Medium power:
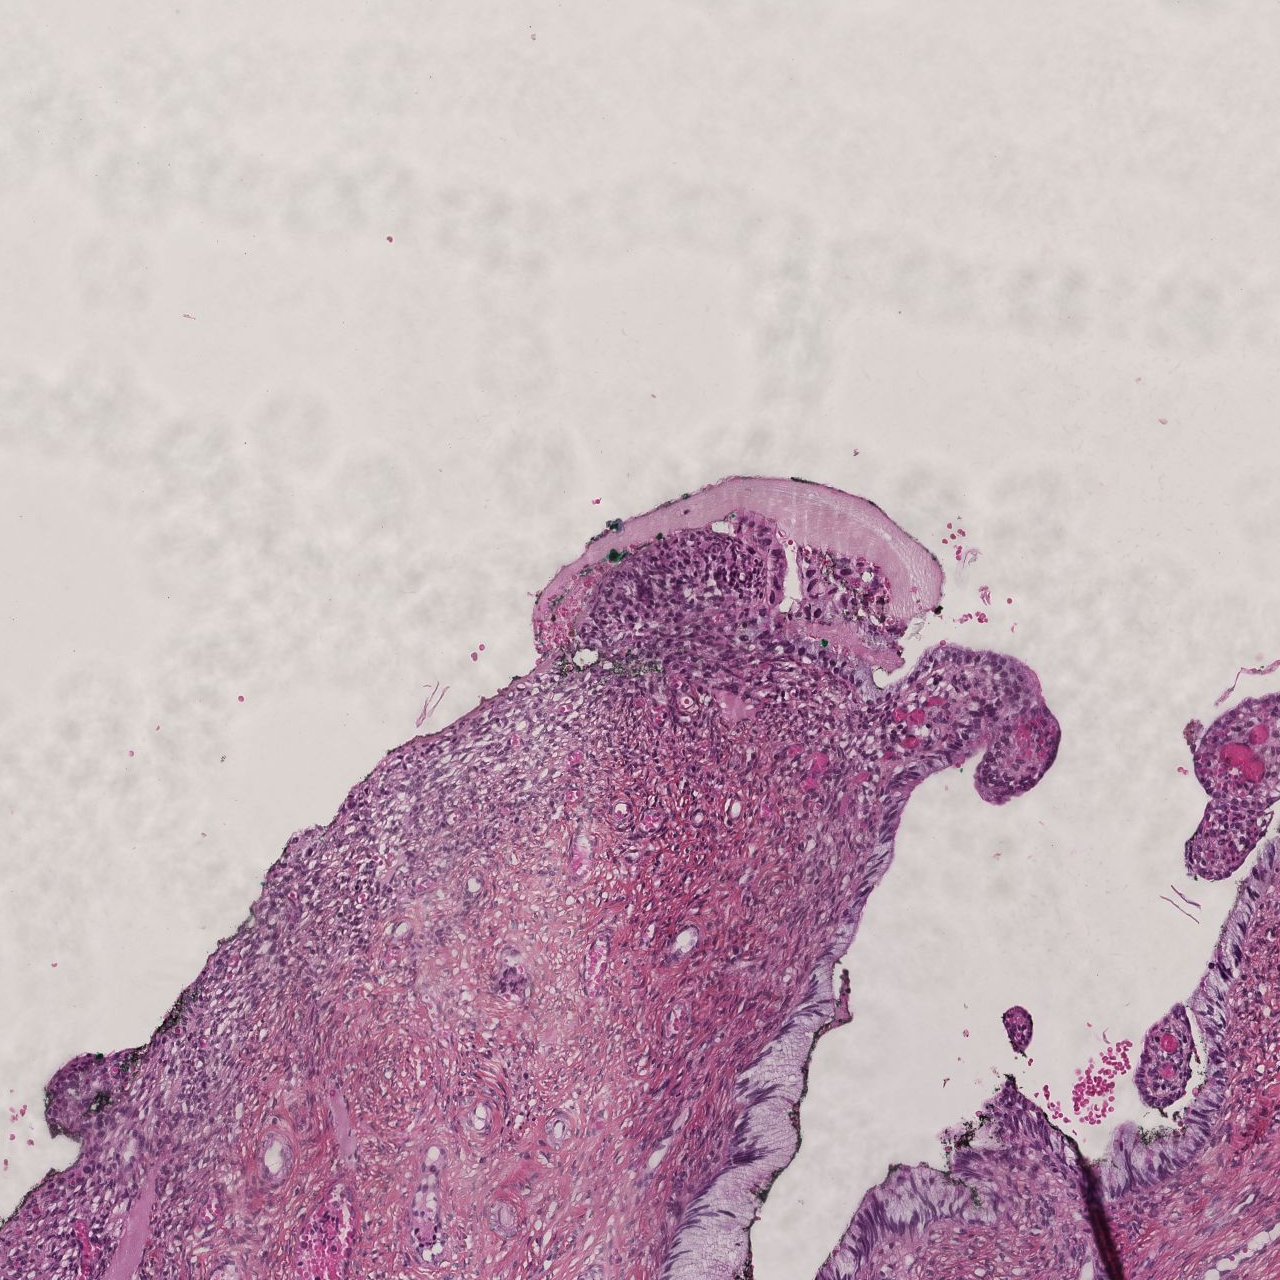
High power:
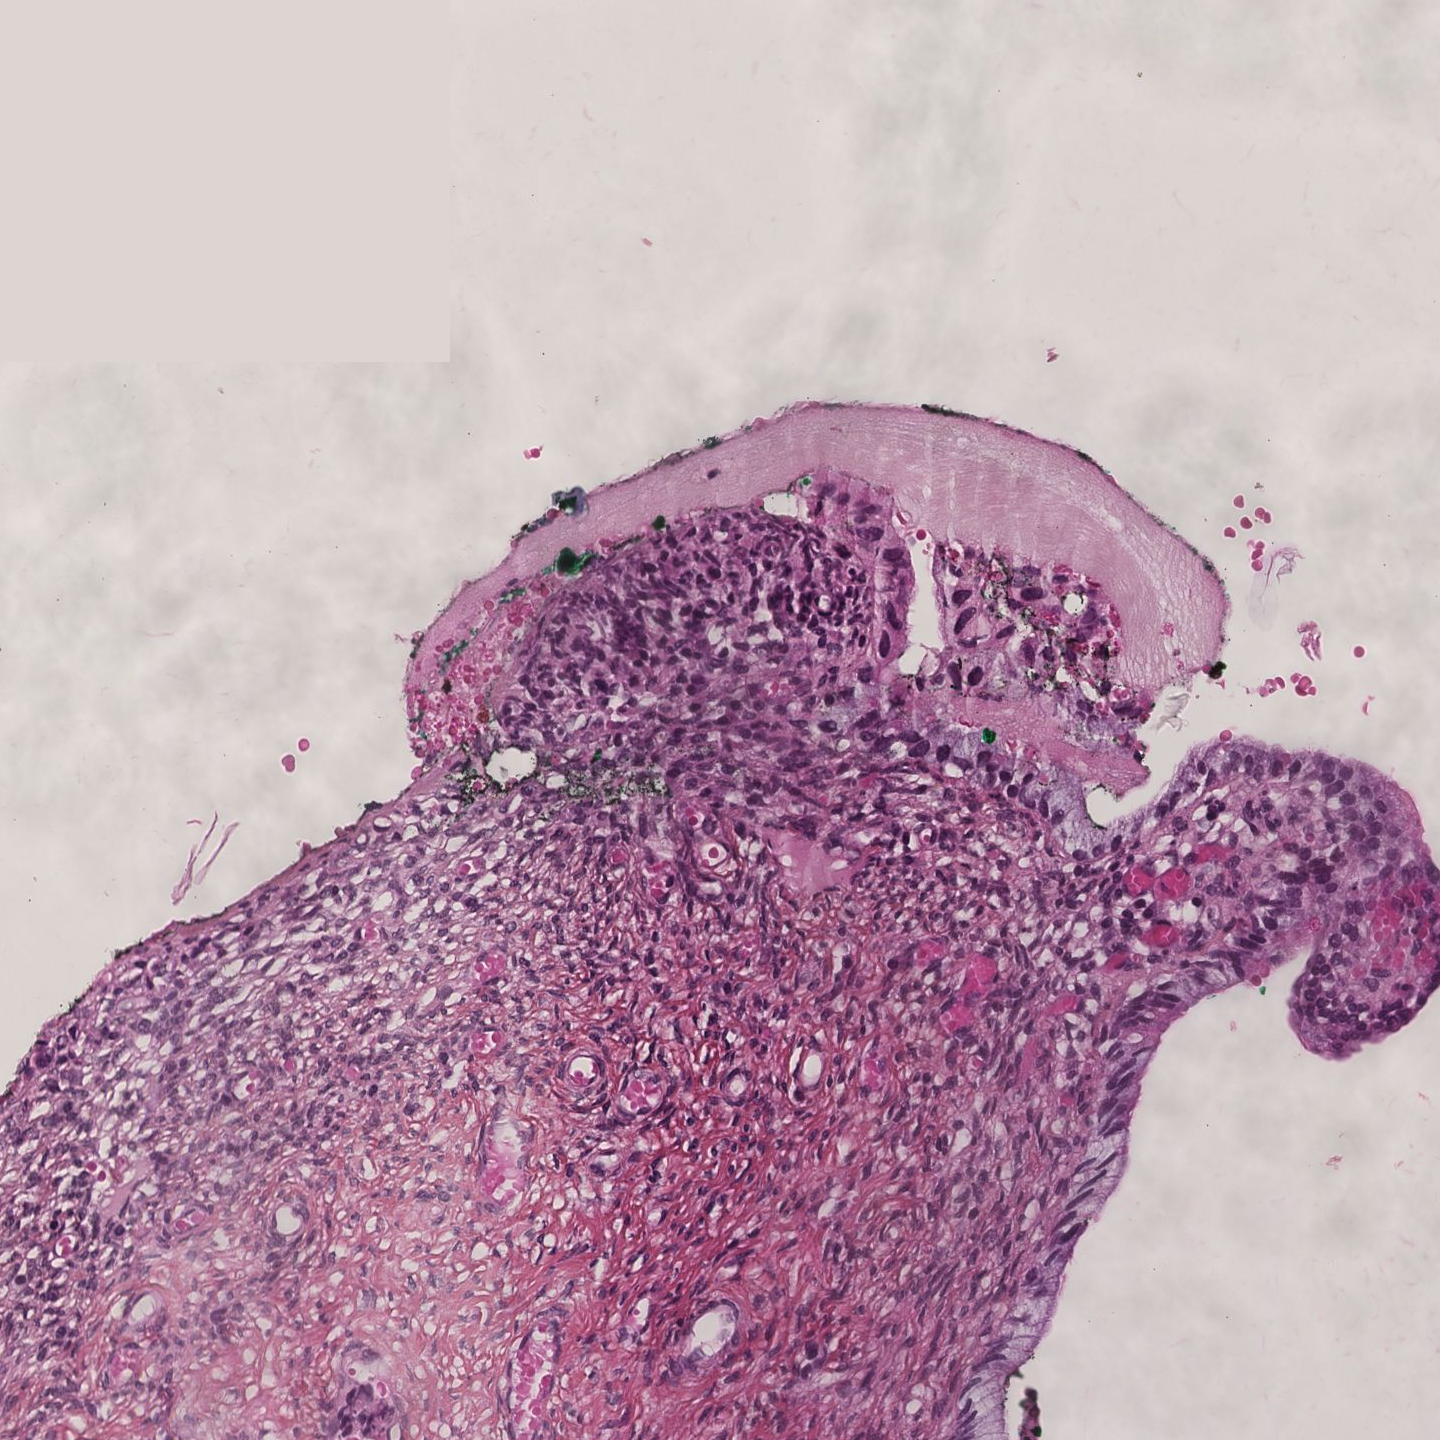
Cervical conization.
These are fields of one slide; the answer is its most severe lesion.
Slide grade: high-grade squamous intraepithelial lesion.